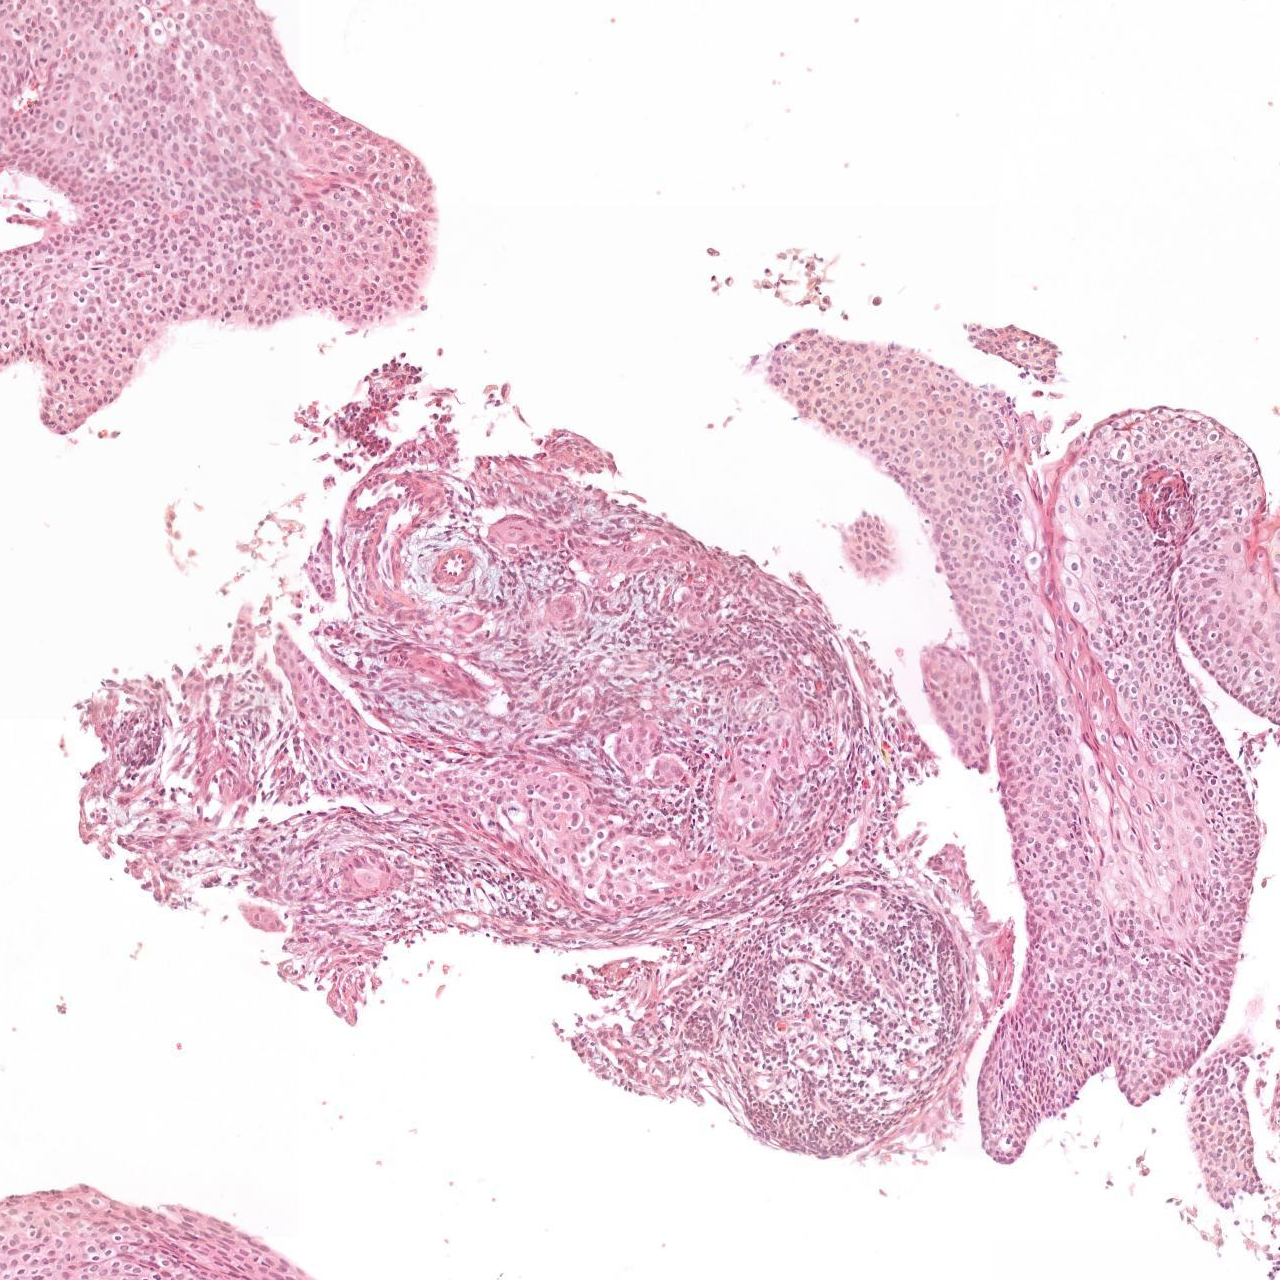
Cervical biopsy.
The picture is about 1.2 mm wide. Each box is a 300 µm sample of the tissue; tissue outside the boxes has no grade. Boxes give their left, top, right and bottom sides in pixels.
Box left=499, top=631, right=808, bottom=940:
Invasive squamous carcinoma.